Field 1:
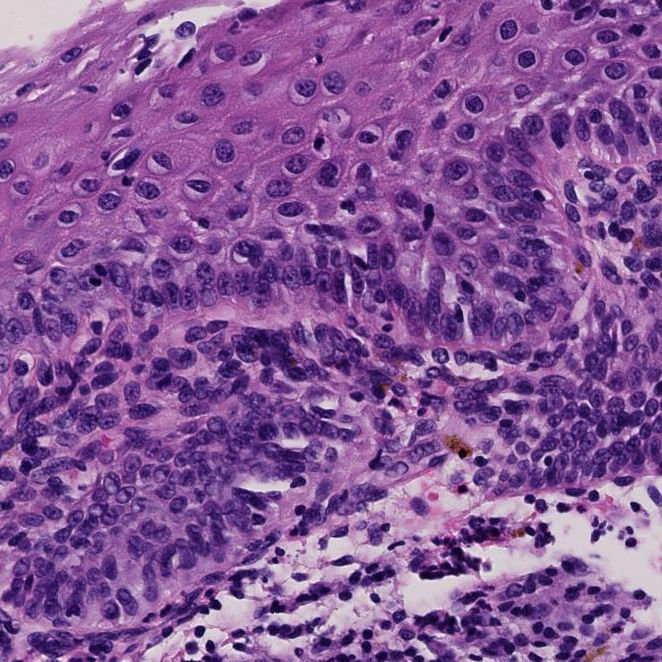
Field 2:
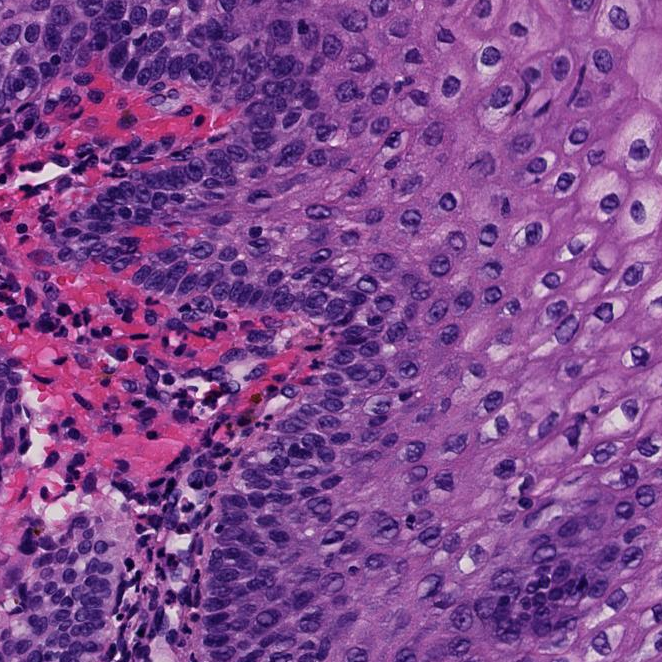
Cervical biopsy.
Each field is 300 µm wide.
Field 1: benign.
Field 2: benign.